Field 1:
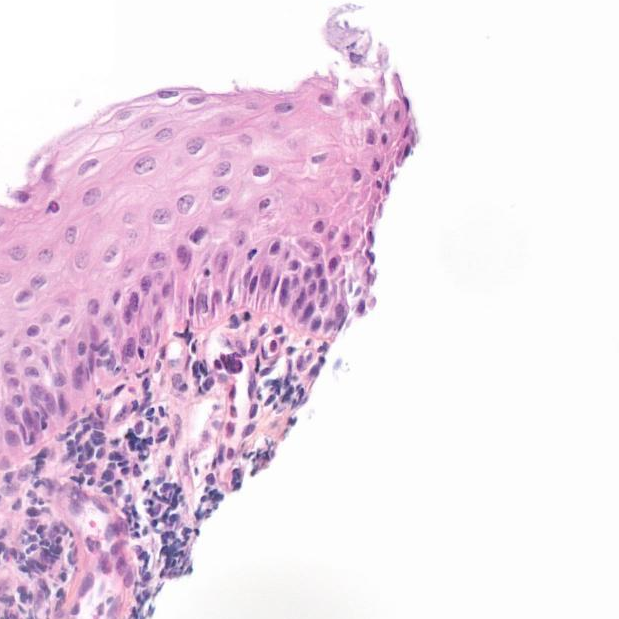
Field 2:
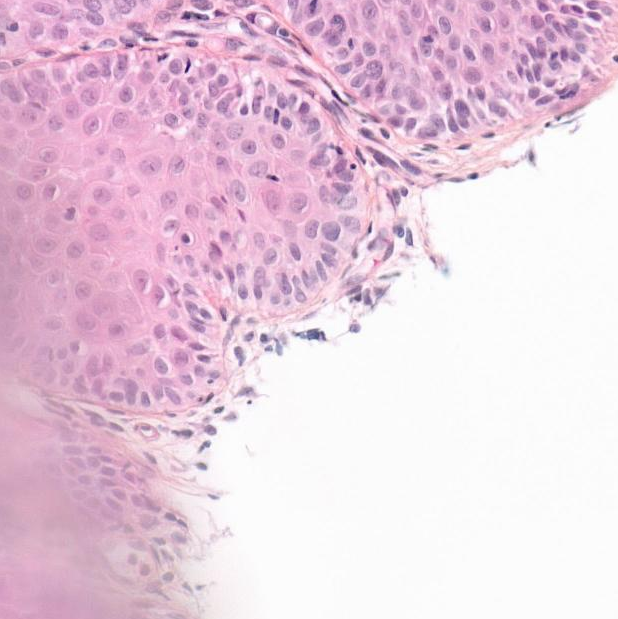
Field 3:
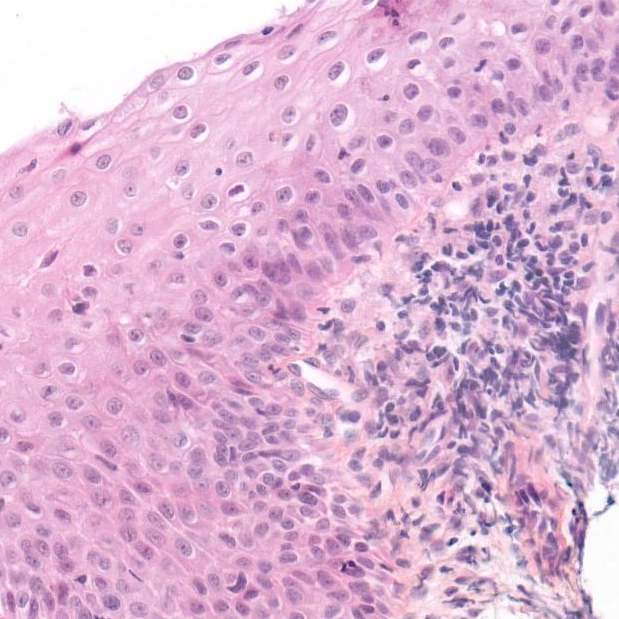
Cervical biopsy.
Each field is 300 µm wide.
Field 1: benign.
Field 2: benign.
Field 3: benign.